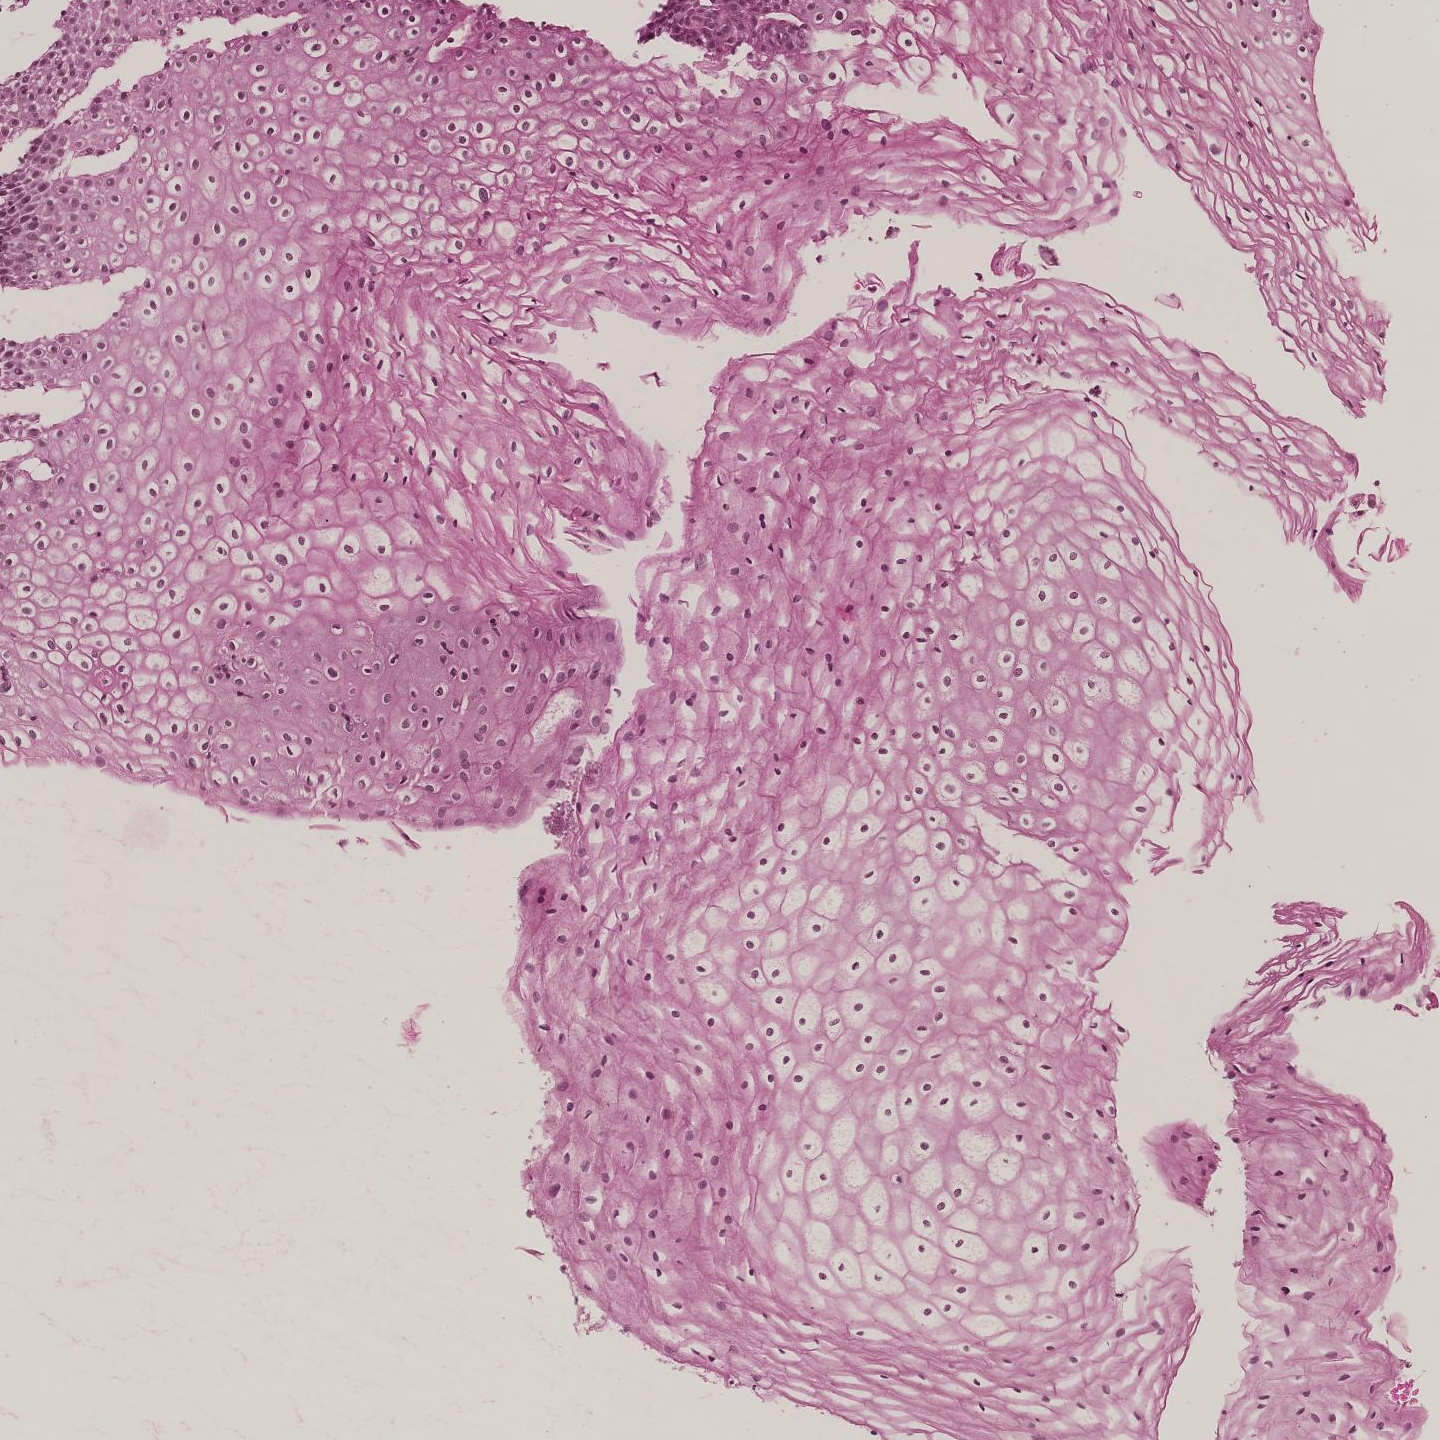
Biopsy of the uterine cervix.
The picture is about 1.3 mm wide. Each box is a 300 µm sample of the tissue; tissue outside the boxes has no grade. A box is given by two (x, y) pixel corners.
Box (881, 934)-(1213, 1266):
Benign.
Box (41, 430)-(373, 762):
Benign.